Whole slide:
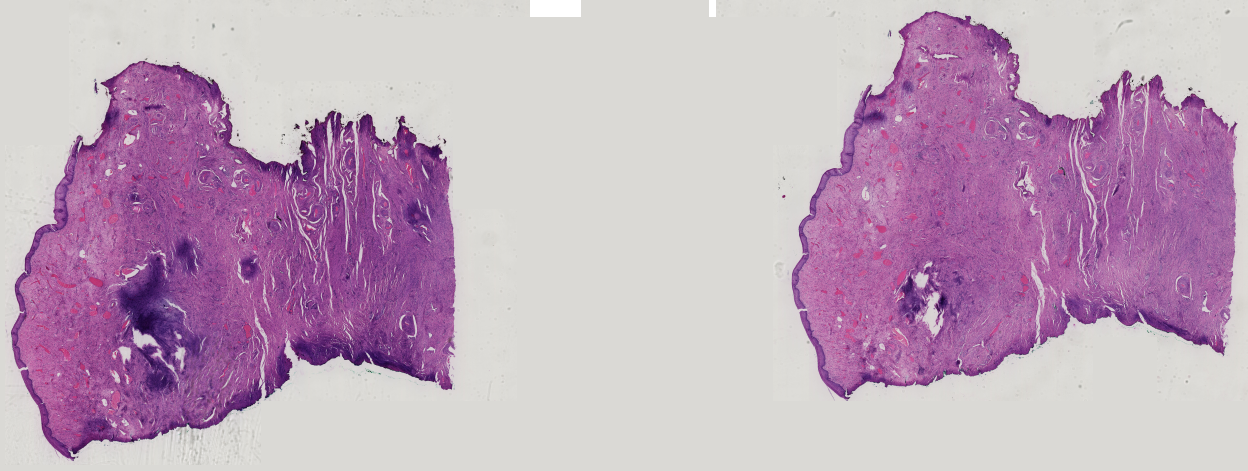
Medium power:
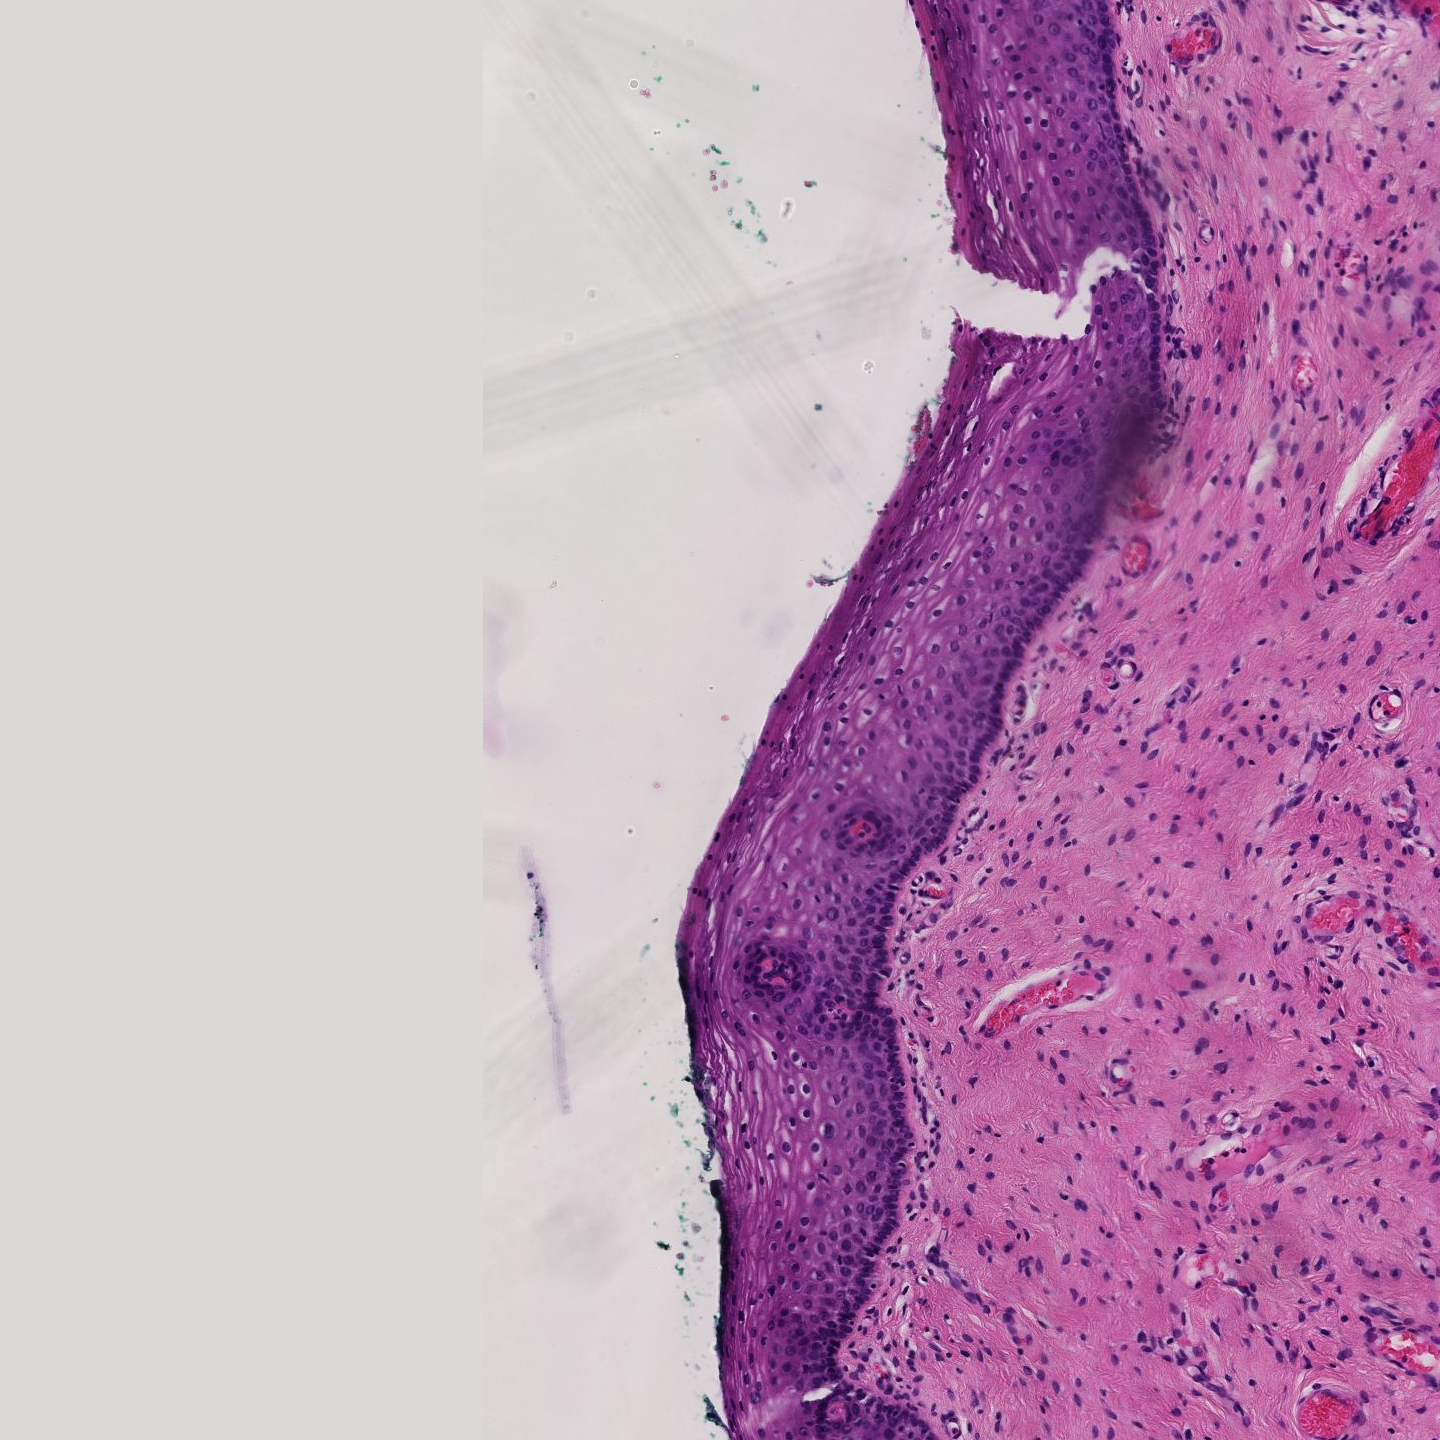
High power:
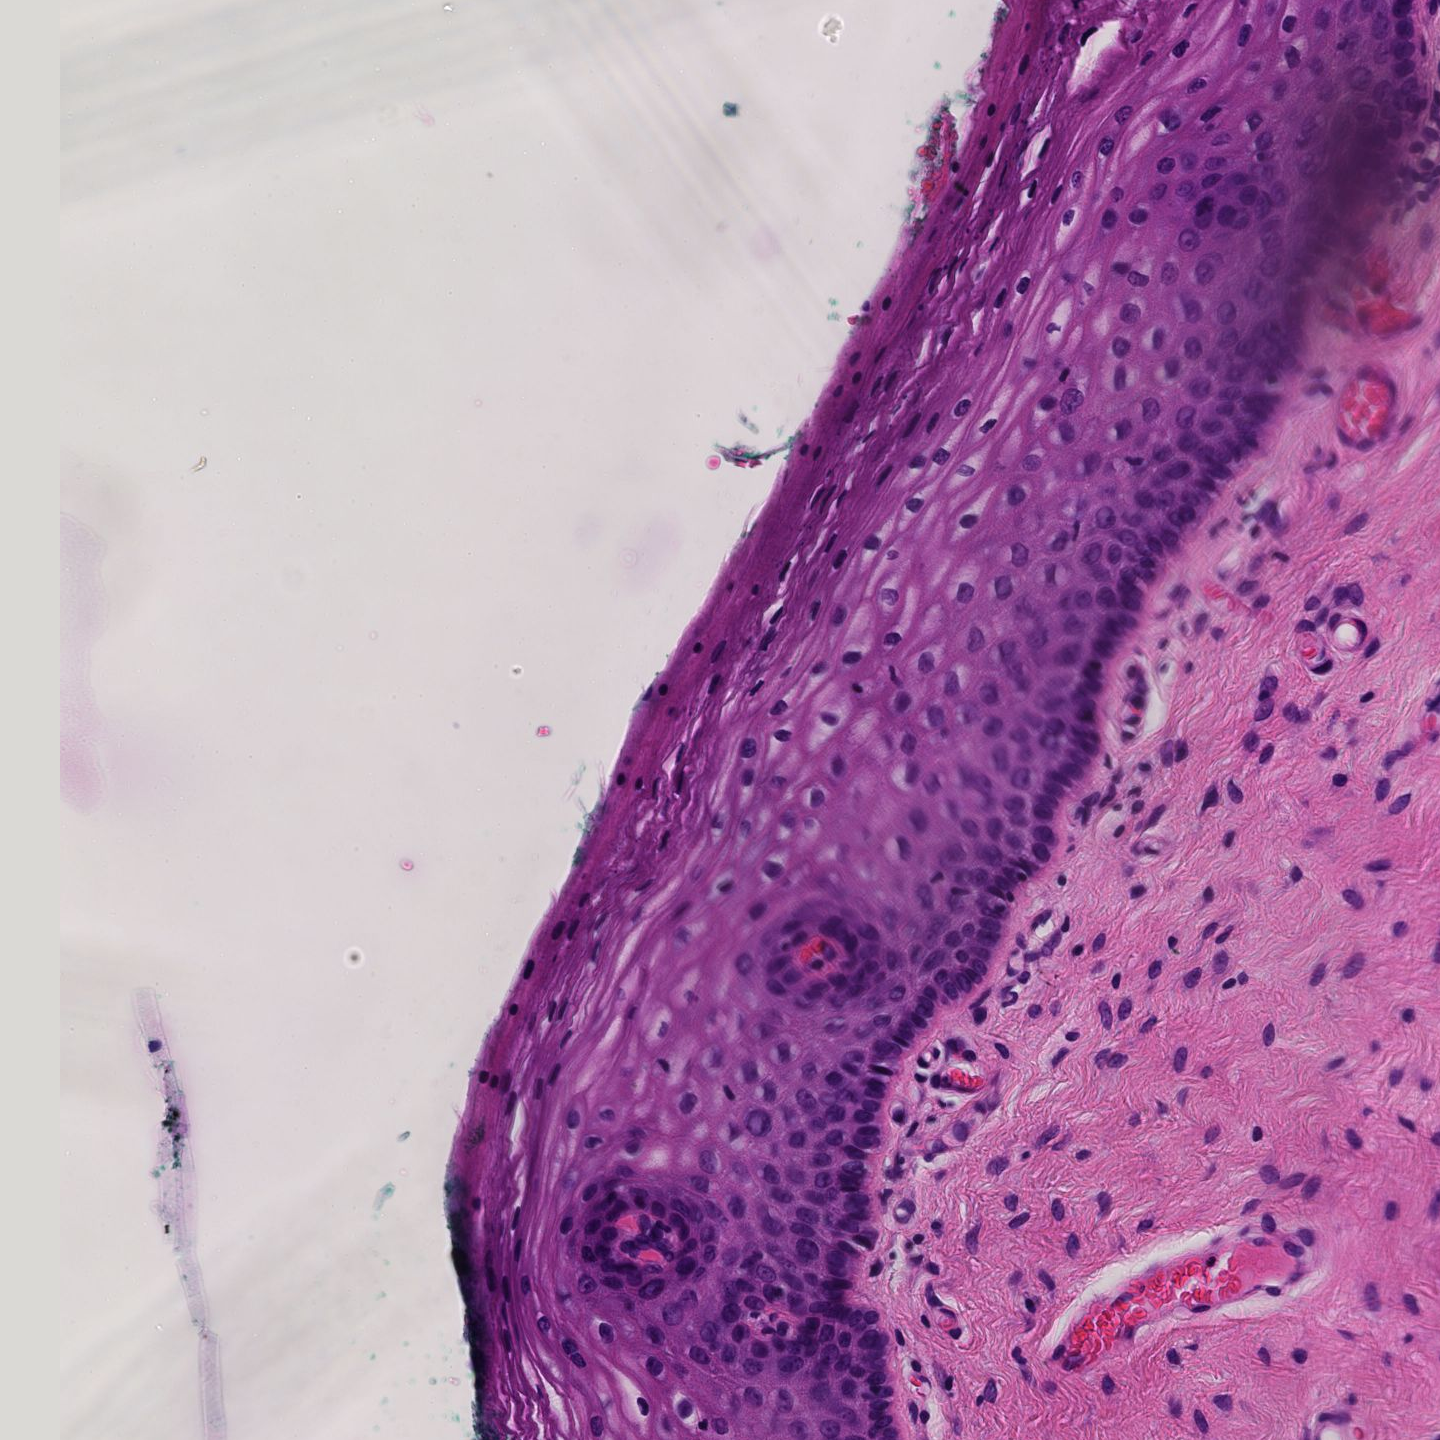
Cone excision of the uterine cervix.
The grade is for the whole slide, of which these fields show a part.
Most severe finding on the slide: benign (normal or subnormal).